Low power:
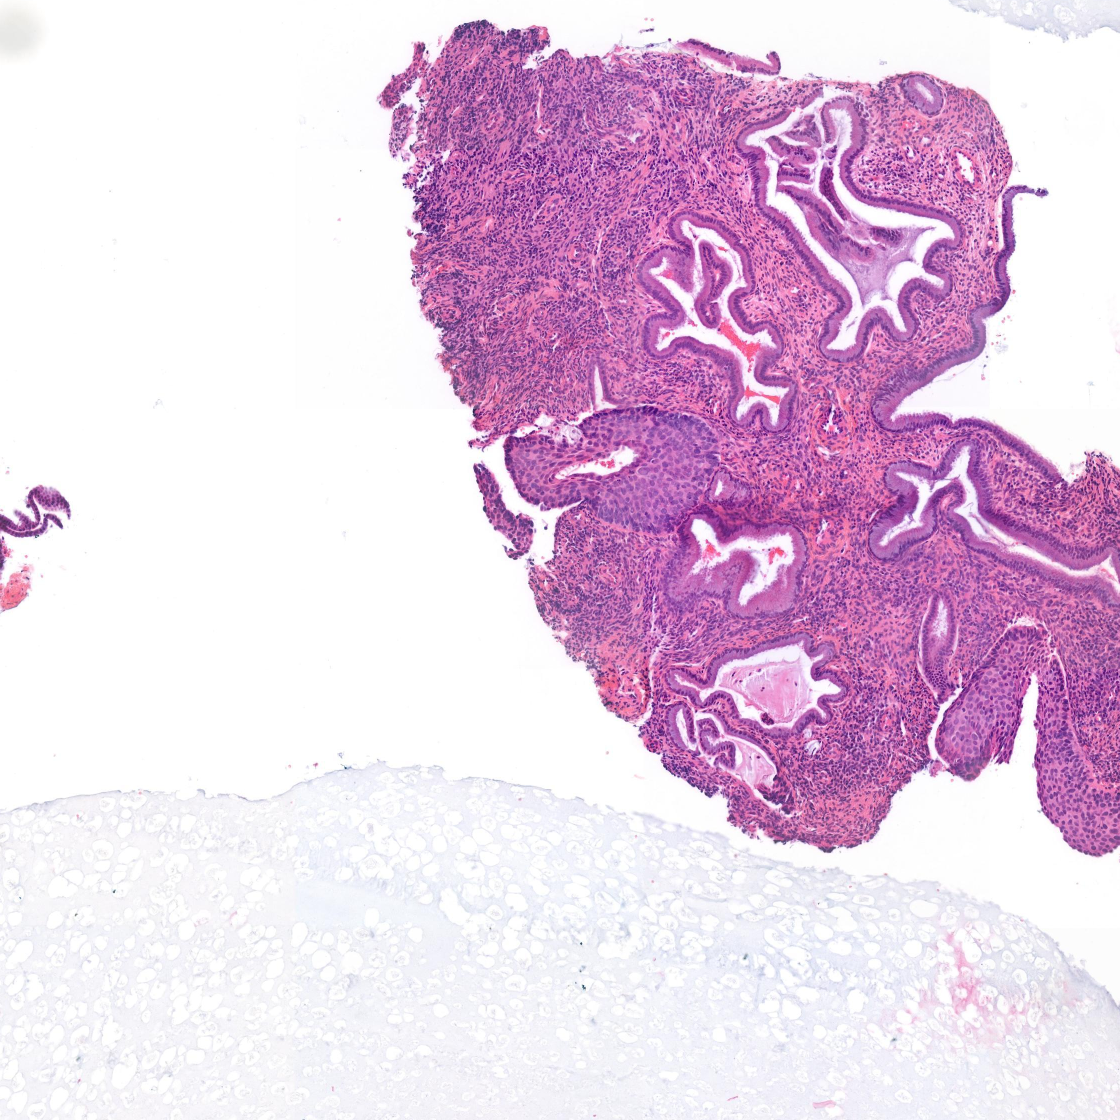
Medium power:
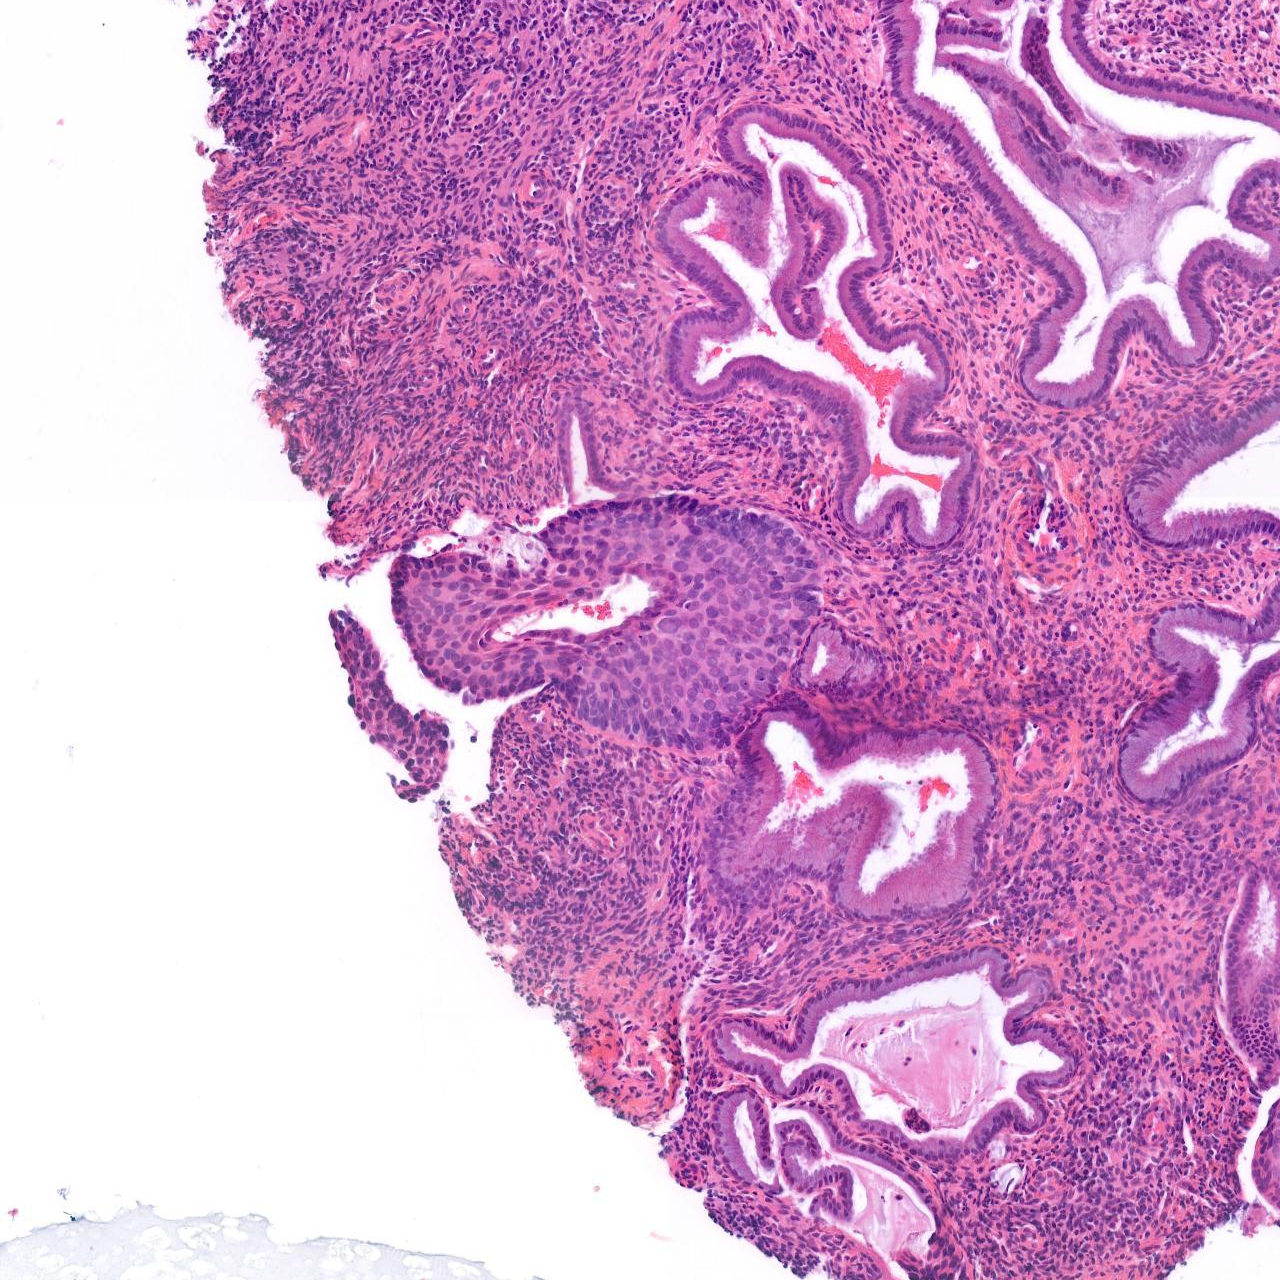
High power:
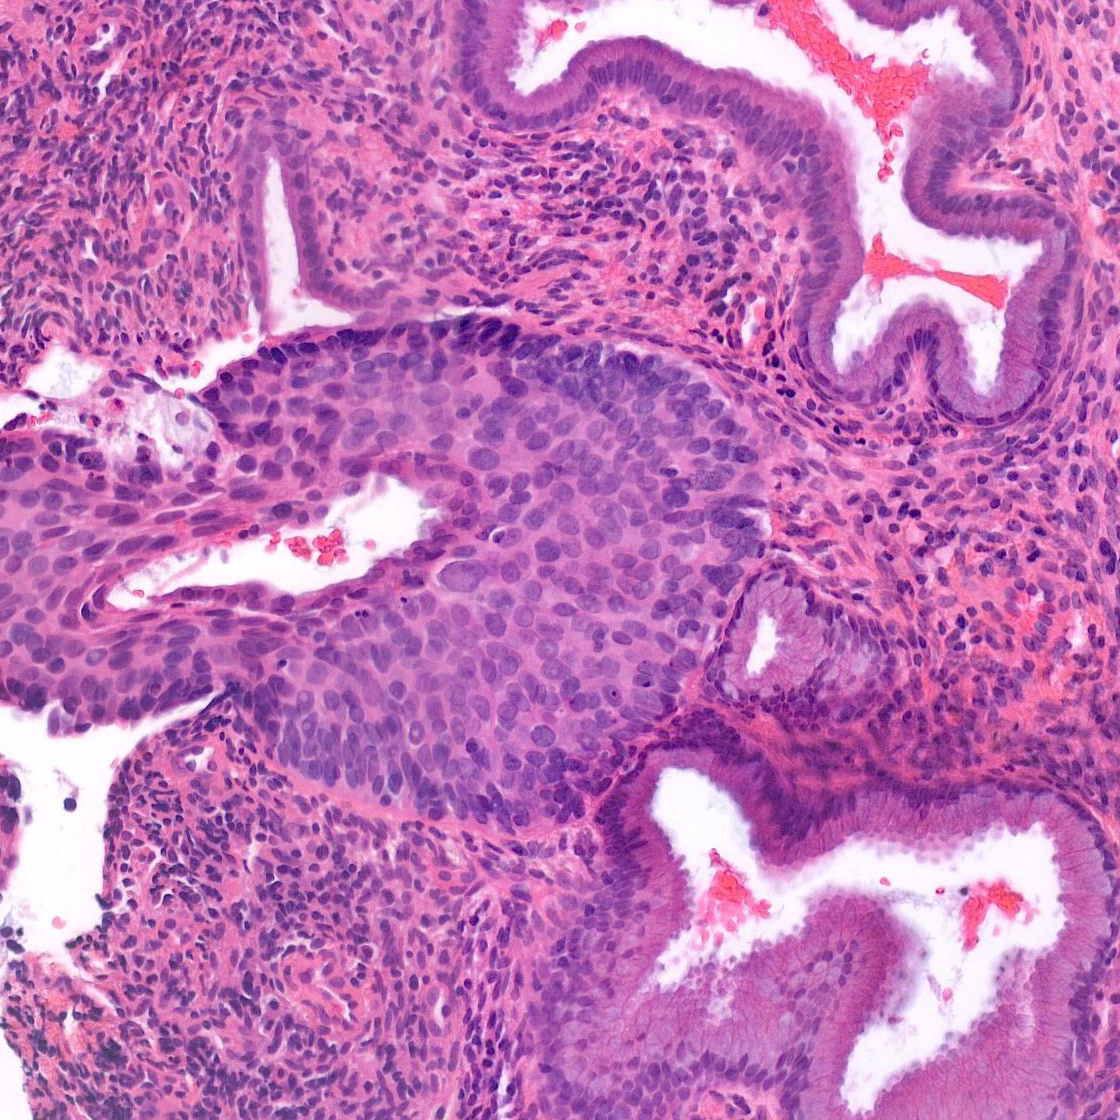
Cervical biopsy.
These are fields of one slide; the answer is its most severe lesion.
Slide grade: HSIL (high-grade squamous intraepithelial lesion).